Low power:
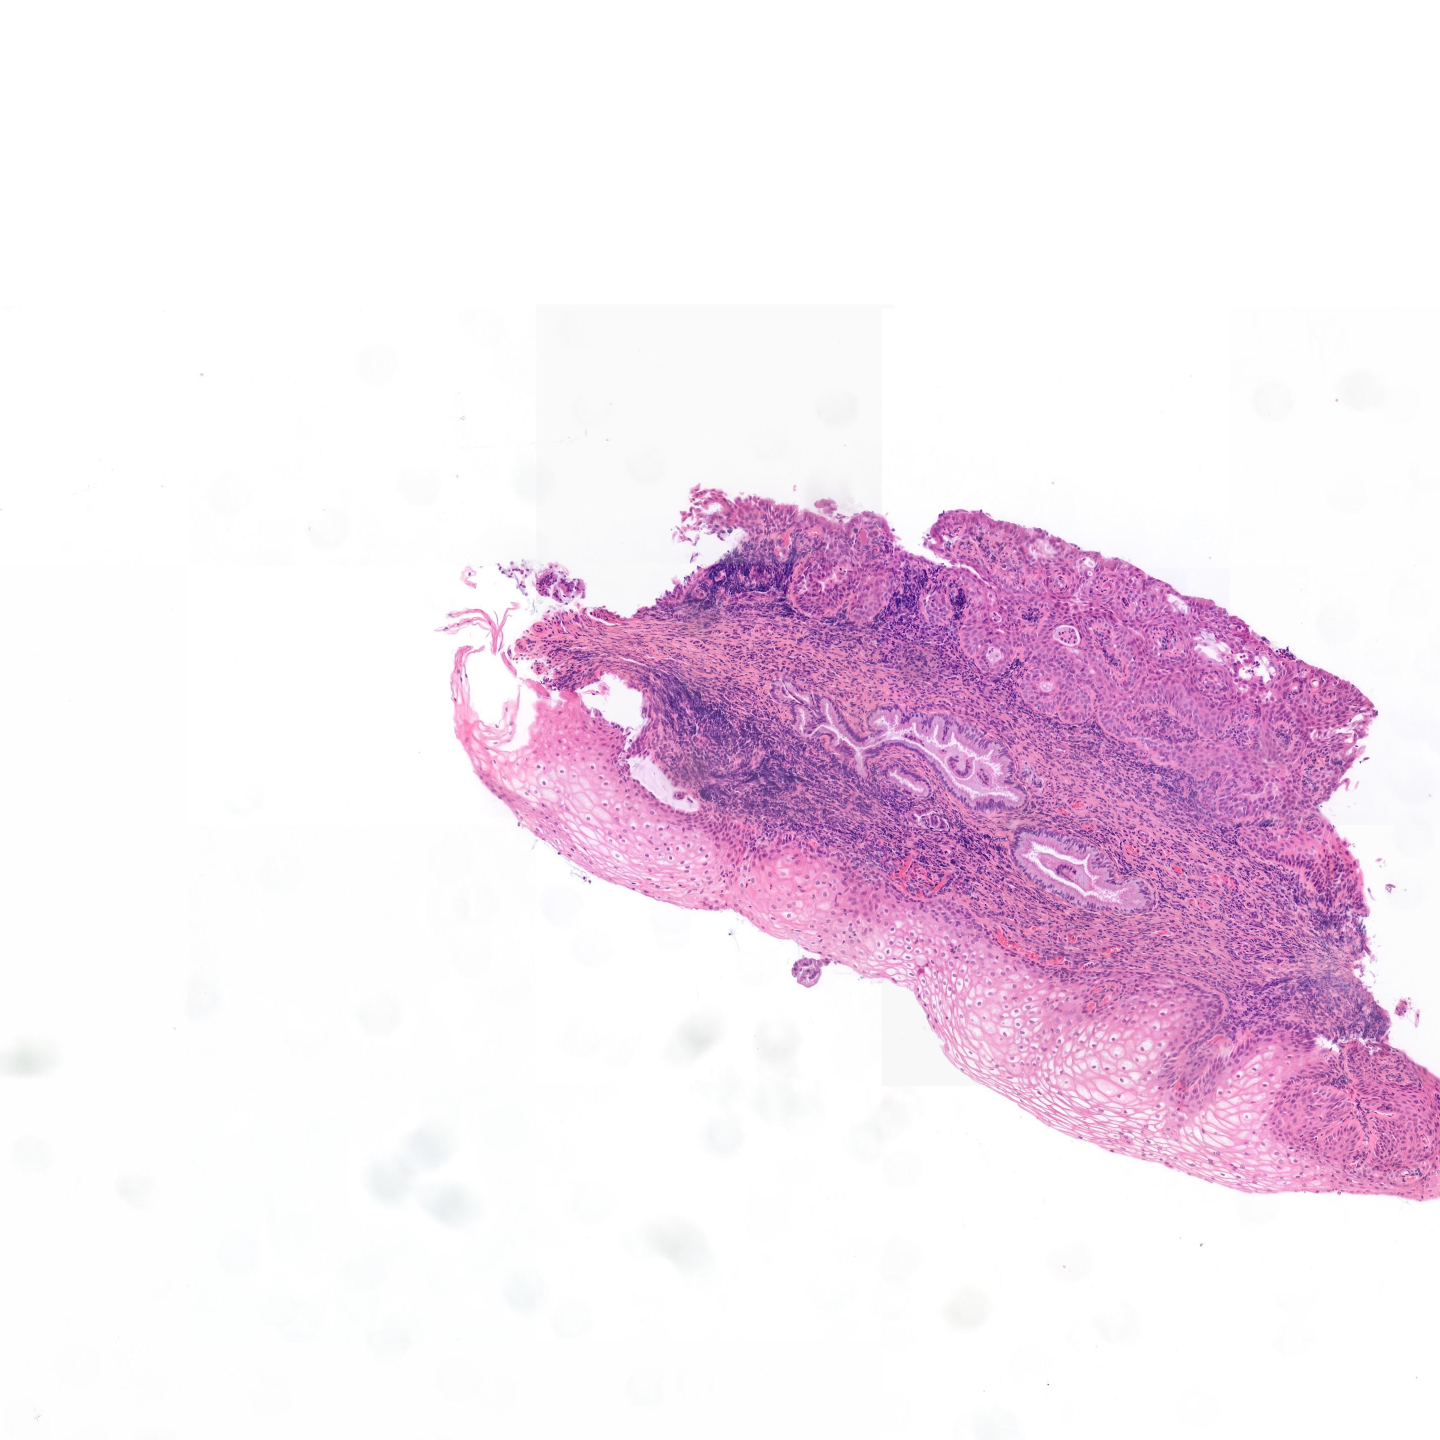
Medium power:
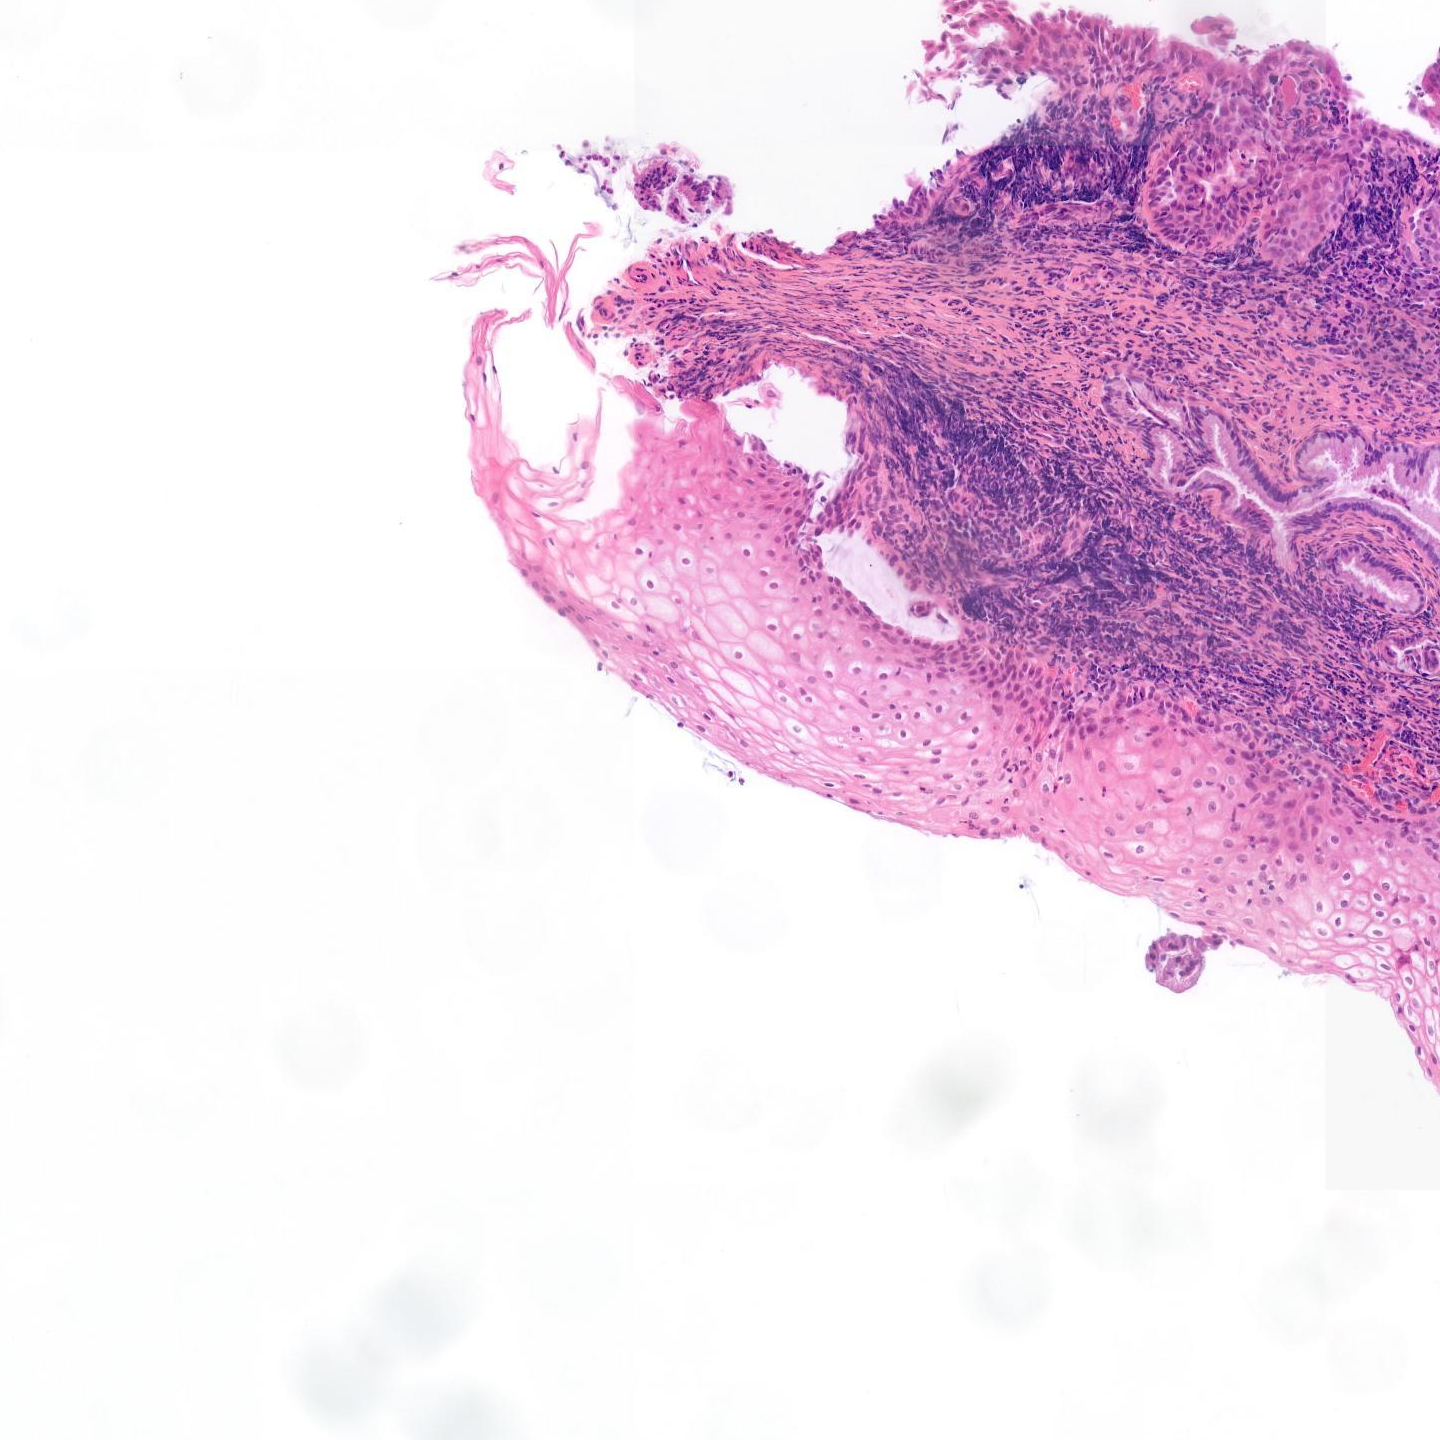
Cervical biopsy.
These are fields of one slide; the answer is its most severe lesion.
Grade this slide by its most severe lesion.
Most severe finding on the slide: benign.